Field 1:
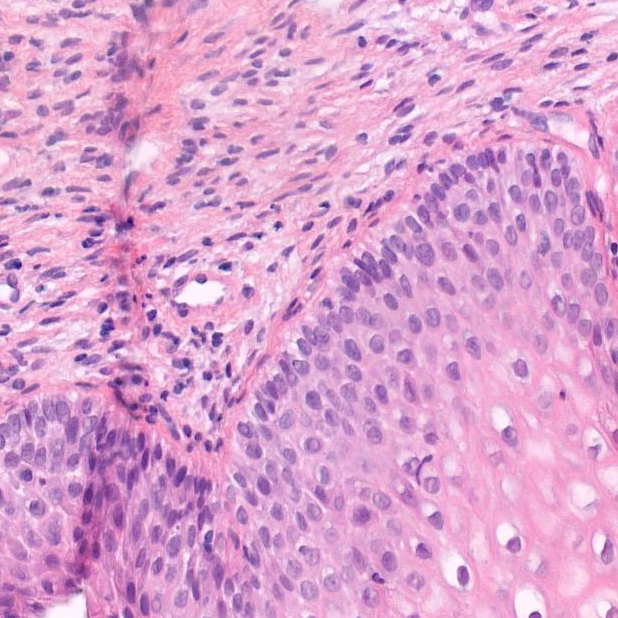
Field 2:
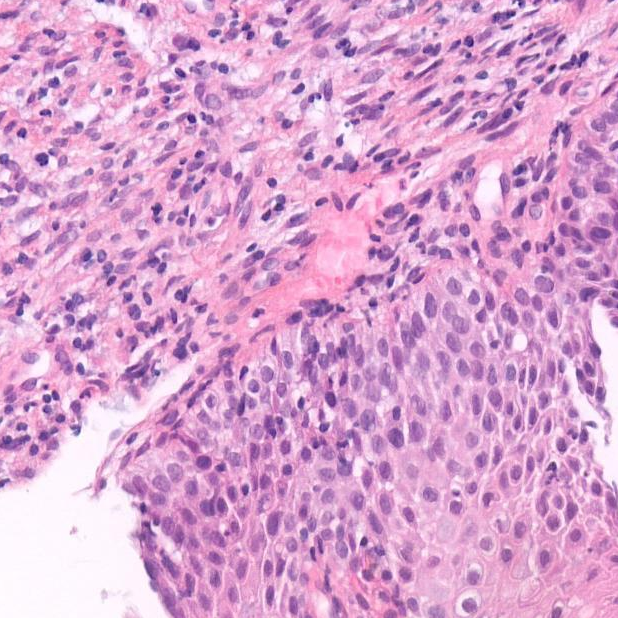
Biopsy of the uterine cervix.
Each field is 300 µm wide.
Field 1: low-grade squamous intraepithelial lesion.
Field 2: low-grade squamous intraepithelial lesion.